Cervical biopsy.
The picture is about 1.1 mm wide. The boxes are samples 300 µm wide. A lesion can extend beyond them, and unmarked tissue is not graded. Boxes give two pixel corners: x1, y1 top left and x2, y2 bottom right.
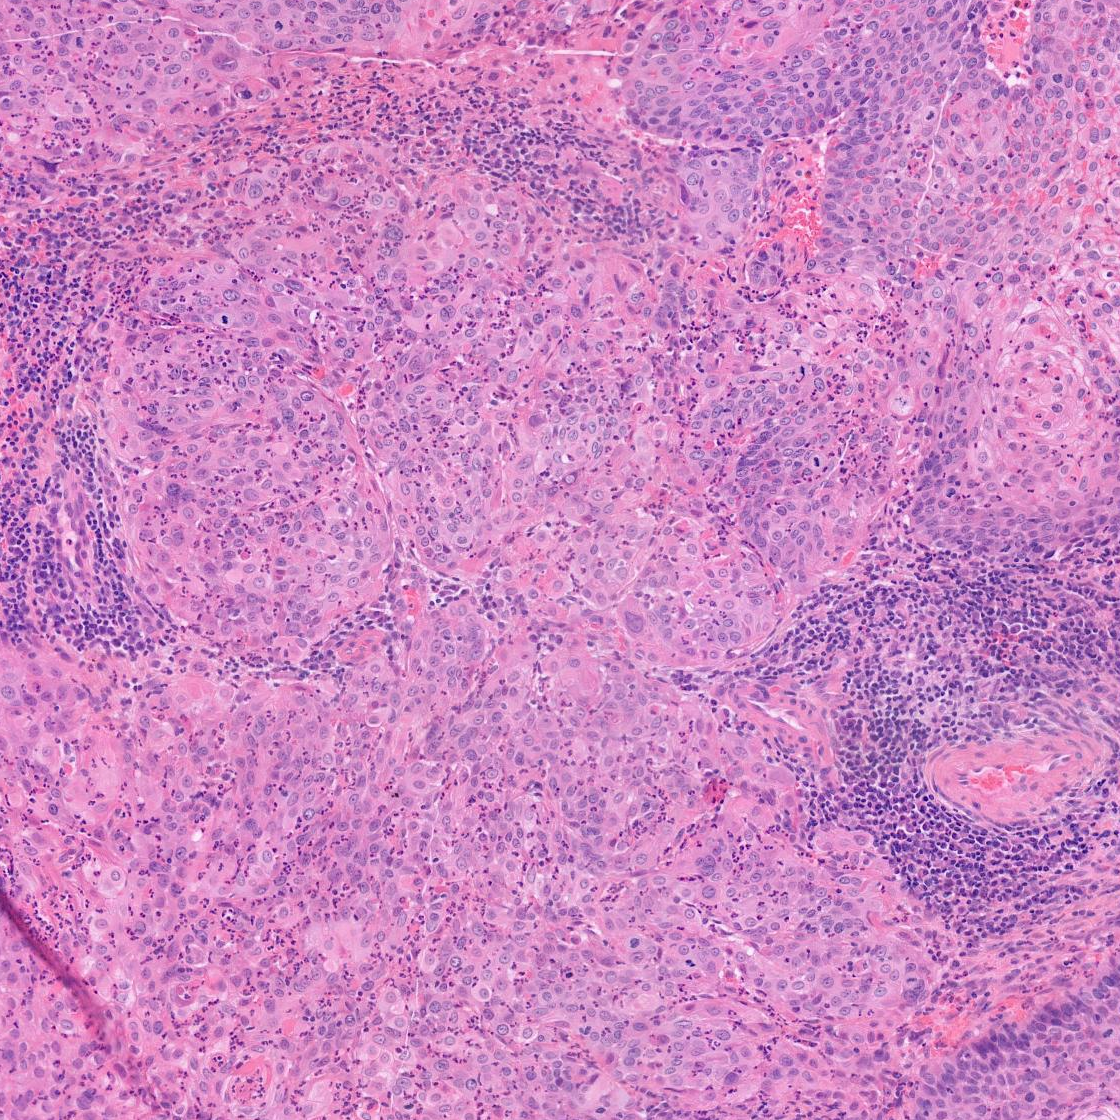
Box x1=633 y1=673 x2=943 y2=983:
Invasive squamous carcinoma.
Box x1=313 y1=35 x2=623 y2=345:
Invasive squamous carcinoma.
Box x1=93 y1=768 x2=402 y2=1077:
Invasive squamous carcinoma.